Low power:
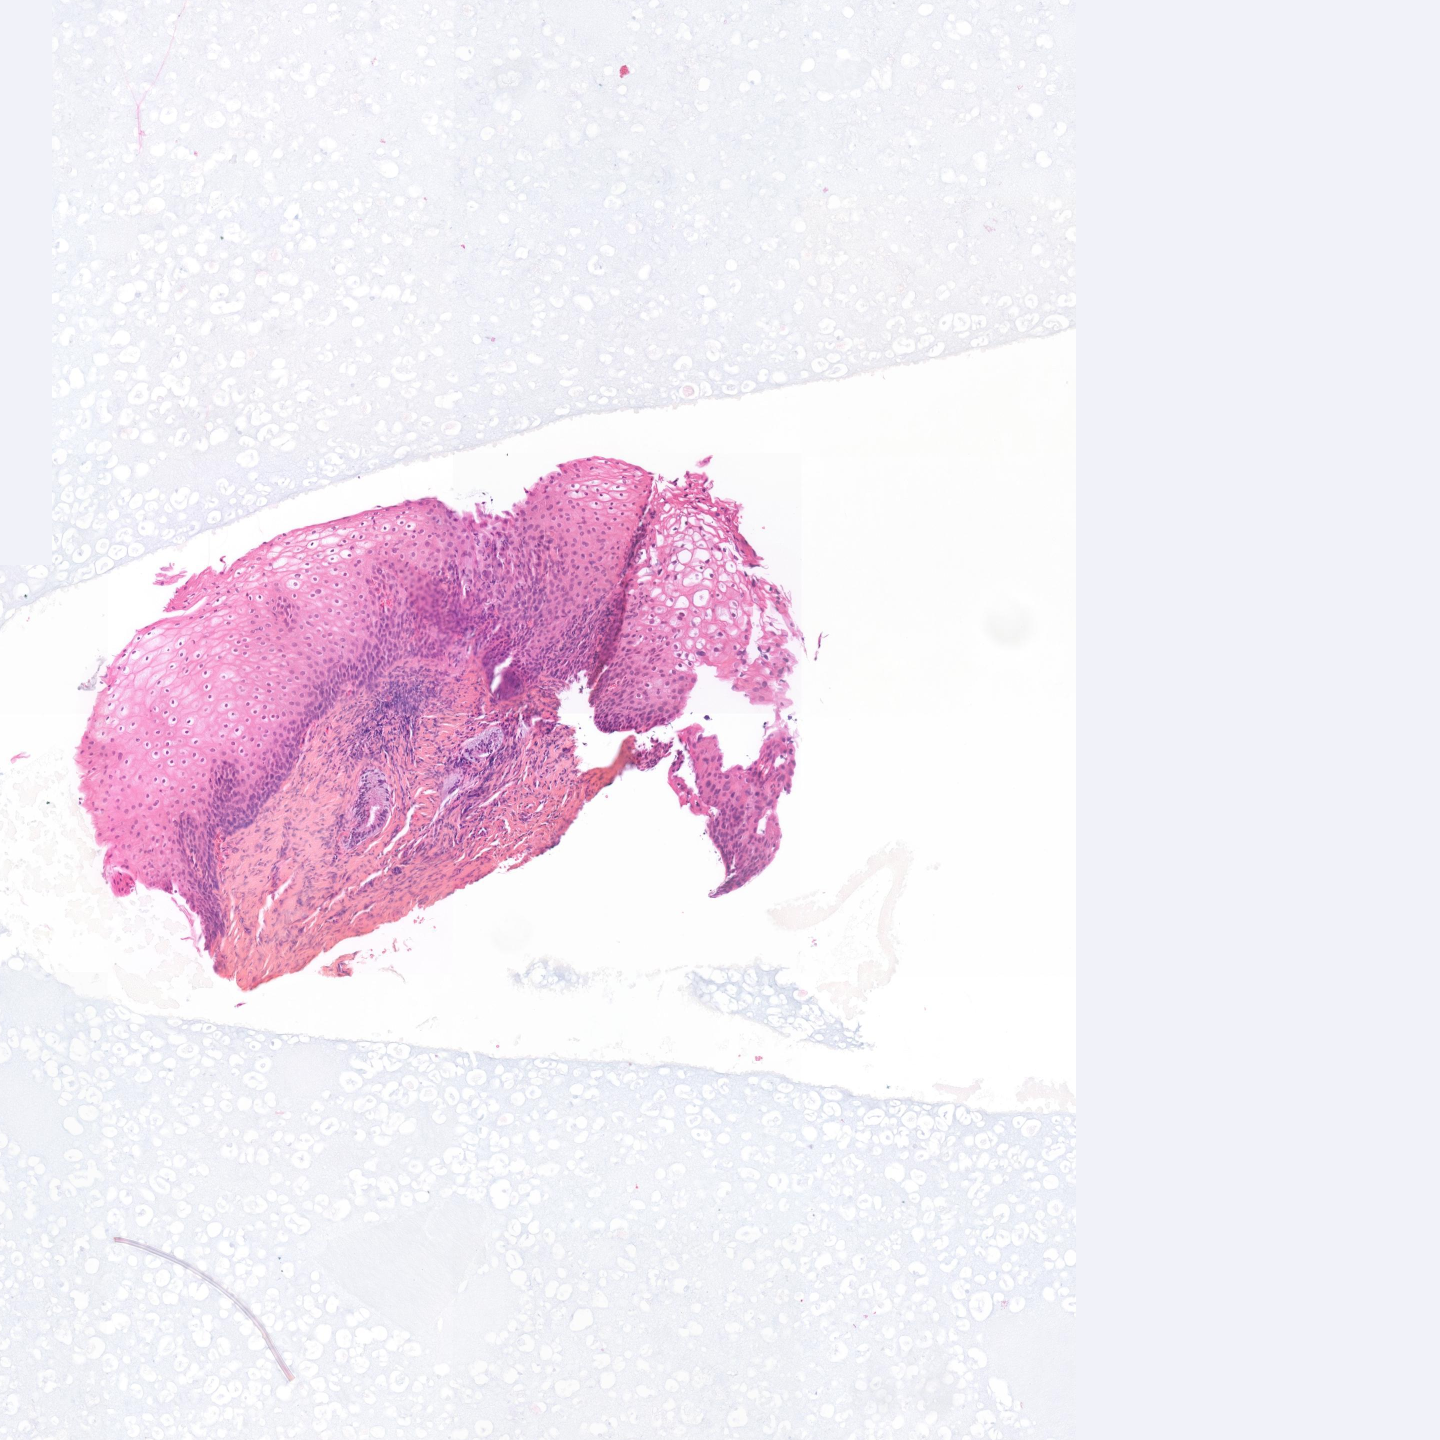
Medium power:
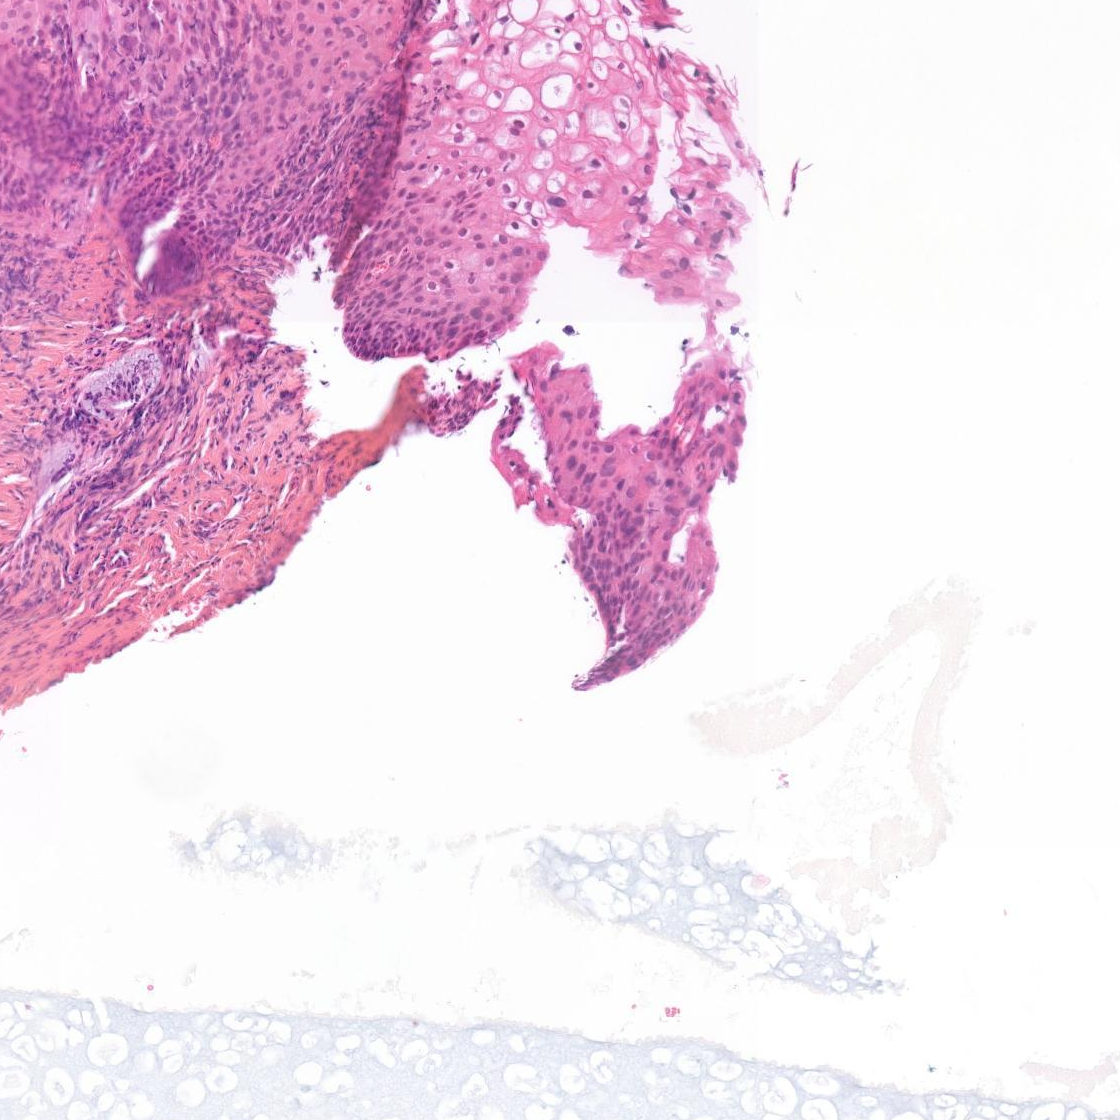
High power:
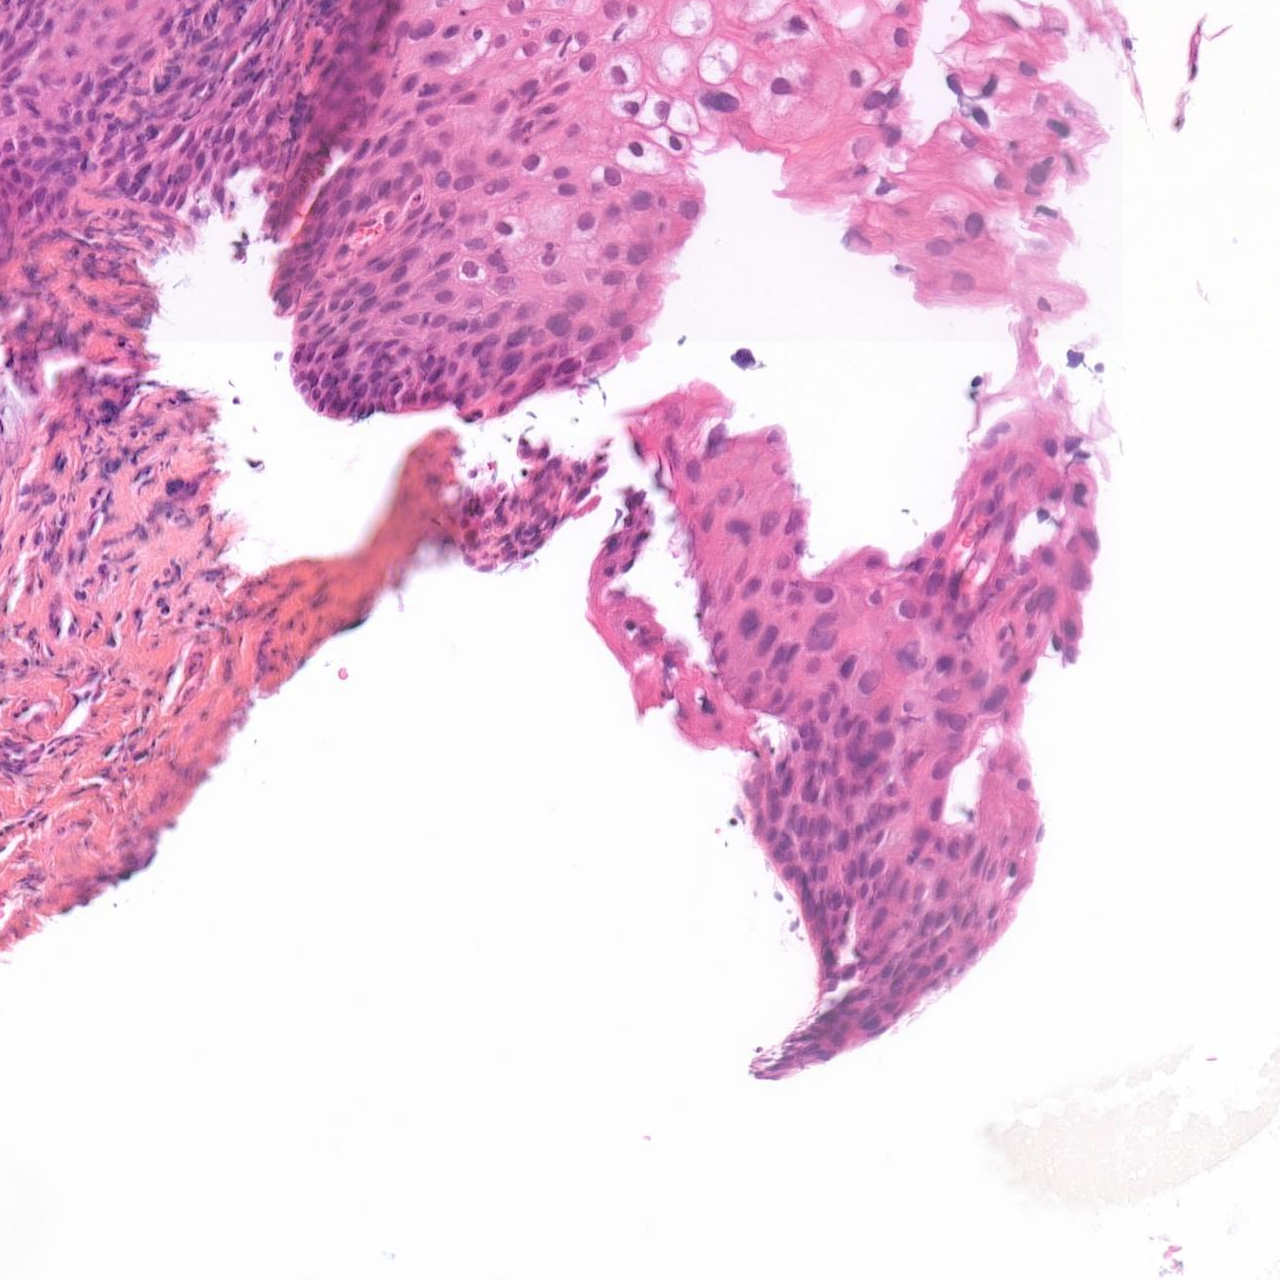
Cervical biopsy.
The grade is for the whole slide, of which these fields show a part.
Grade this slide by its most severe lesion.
Most severe finding on the slide: LSIL (low-grade squamous intraepithelial lesion).